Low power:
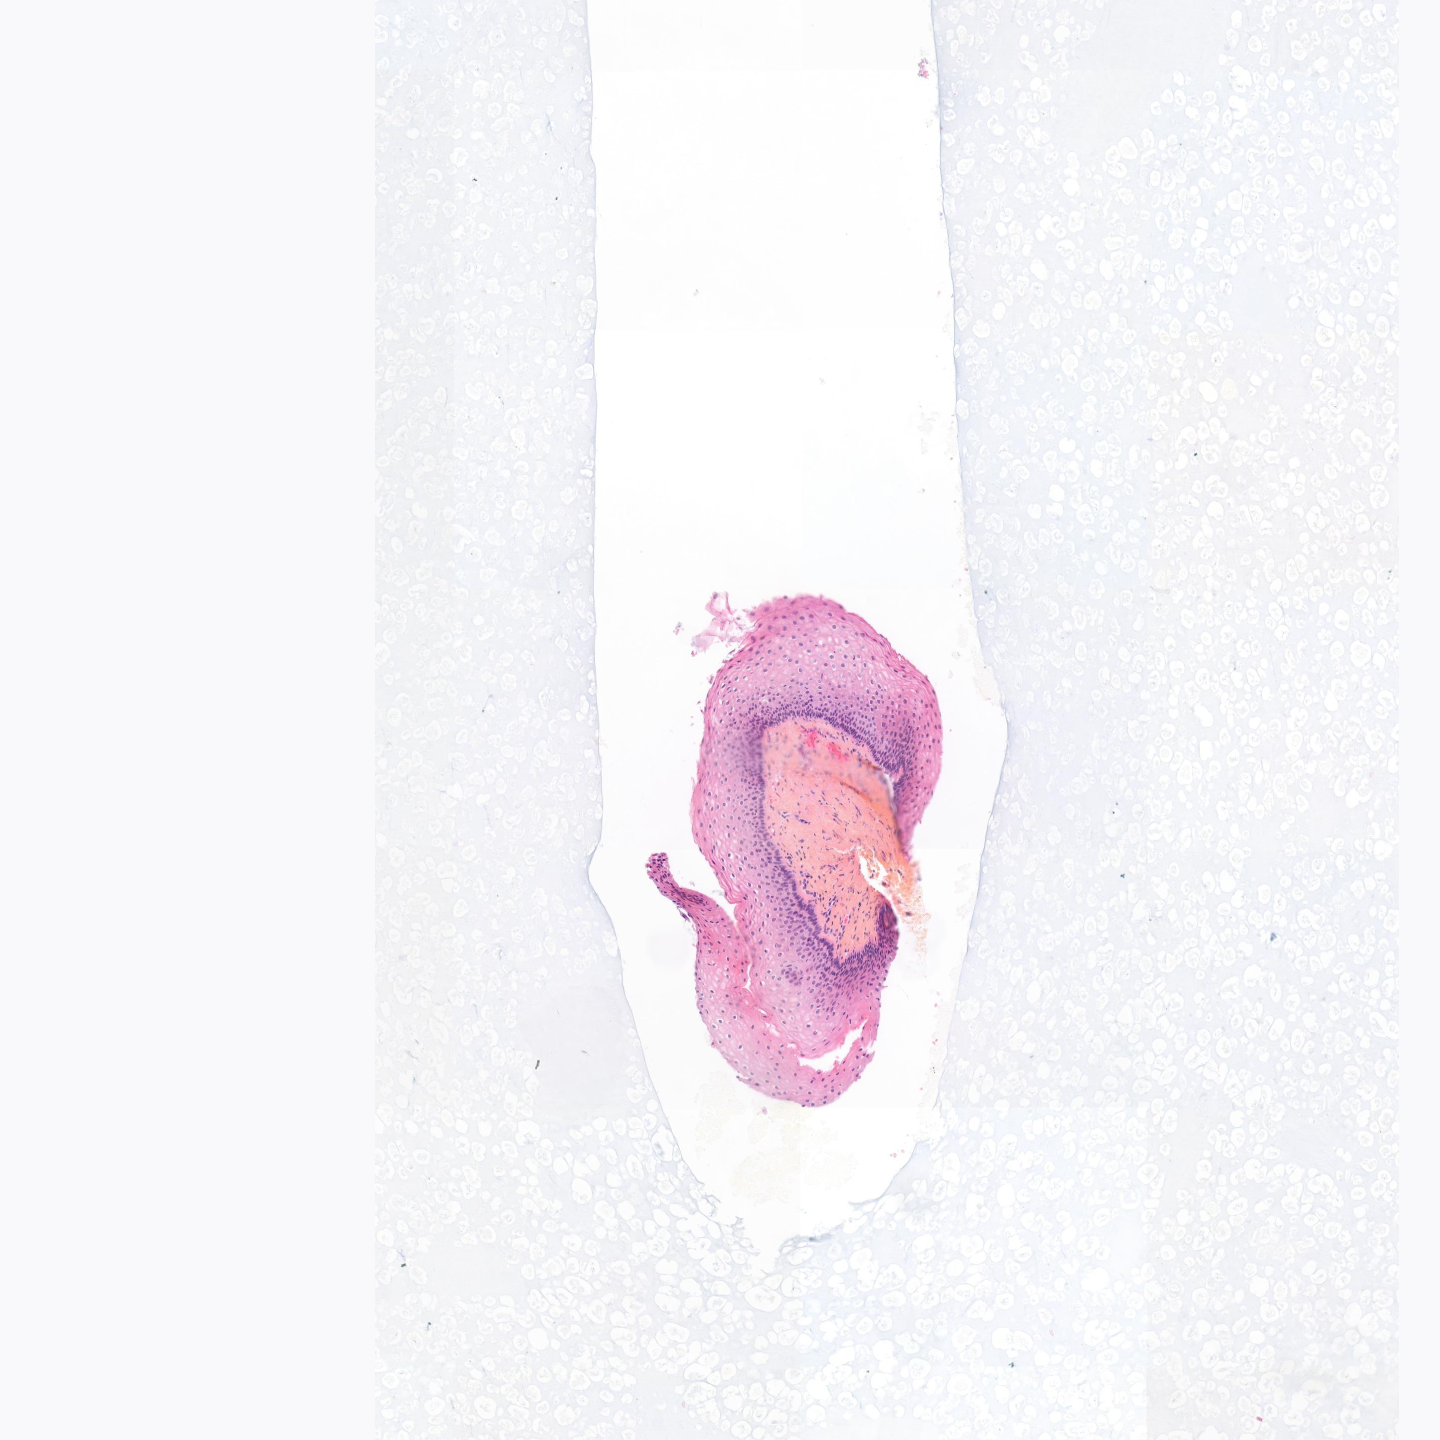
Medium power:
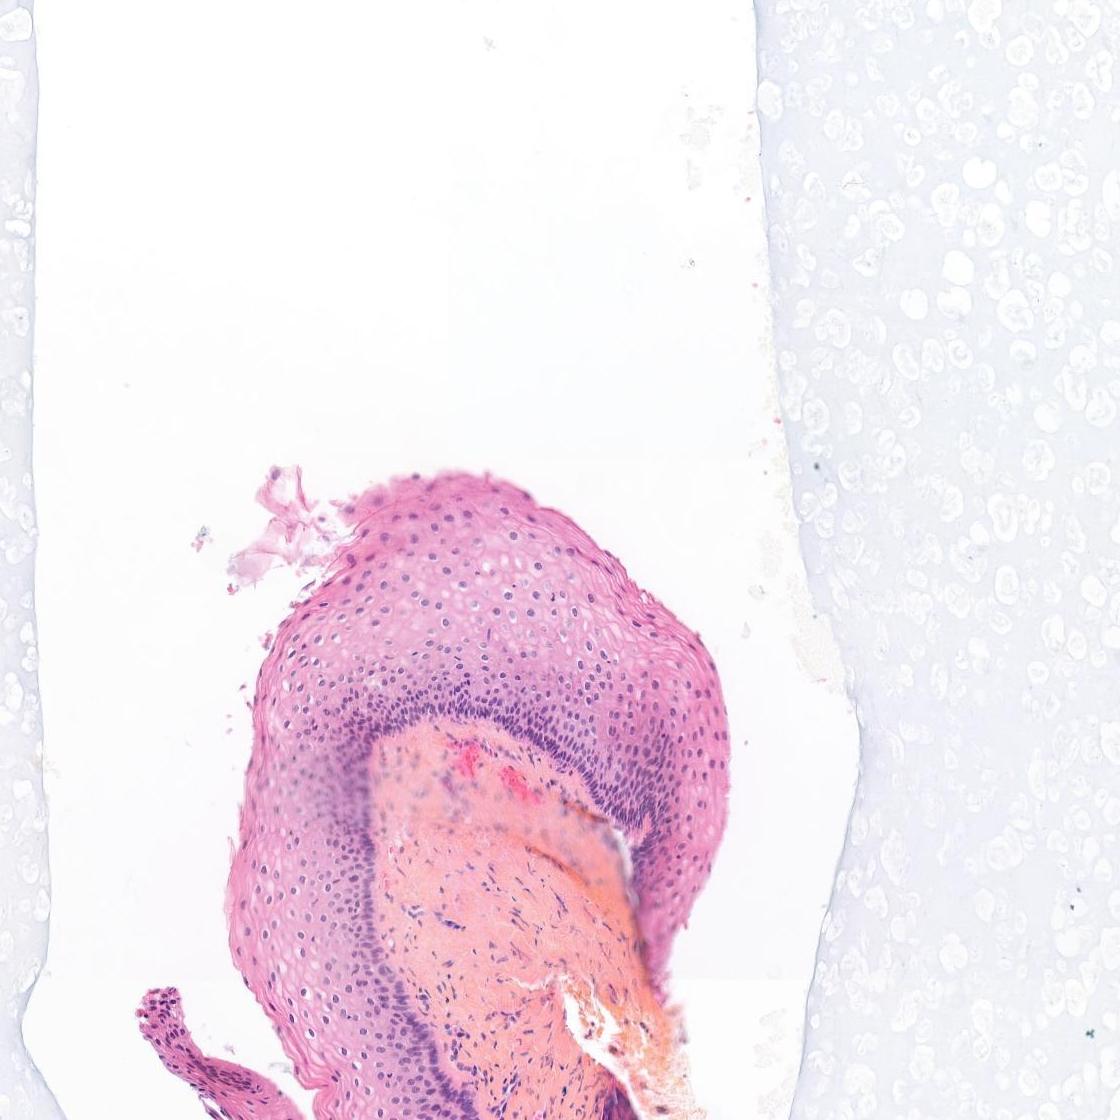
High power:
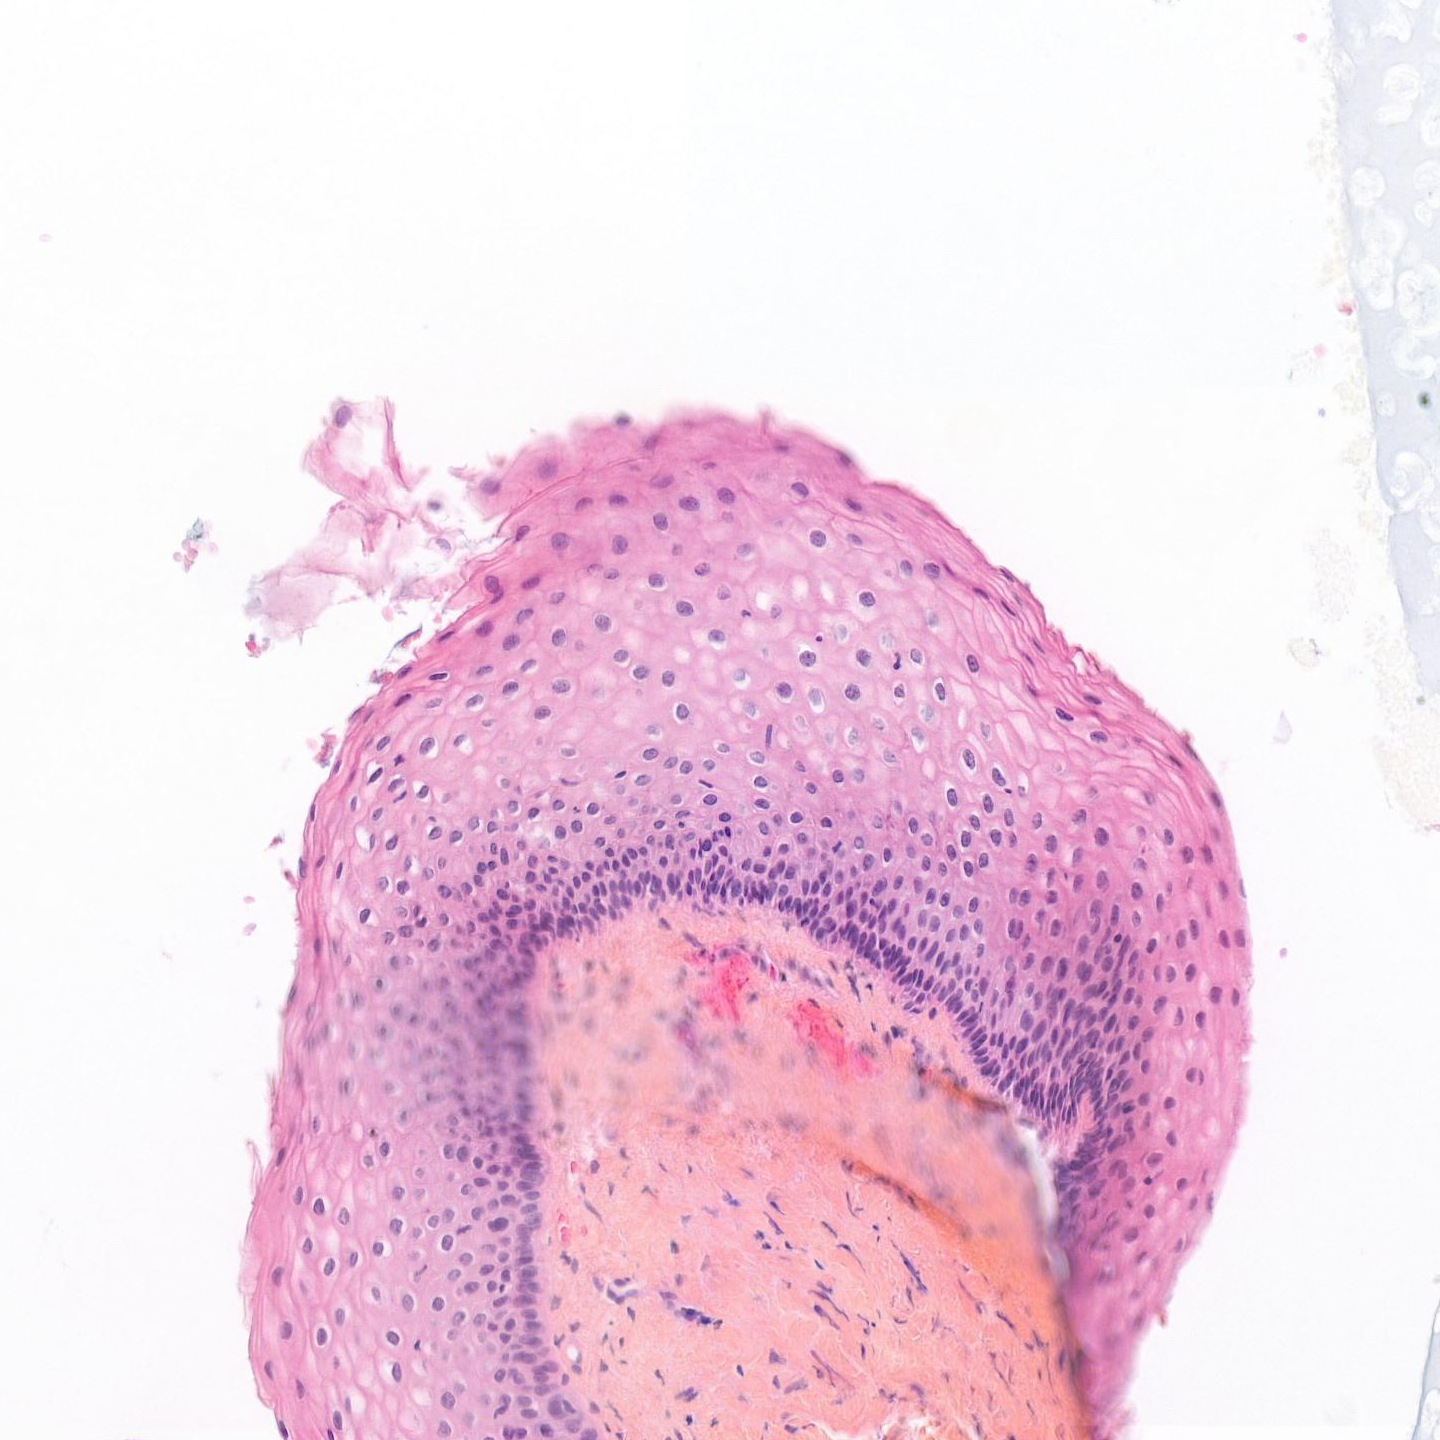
Cervical biopsy.
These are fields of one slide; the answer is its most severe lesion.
Low-grade squamous intraepithelial lesion.